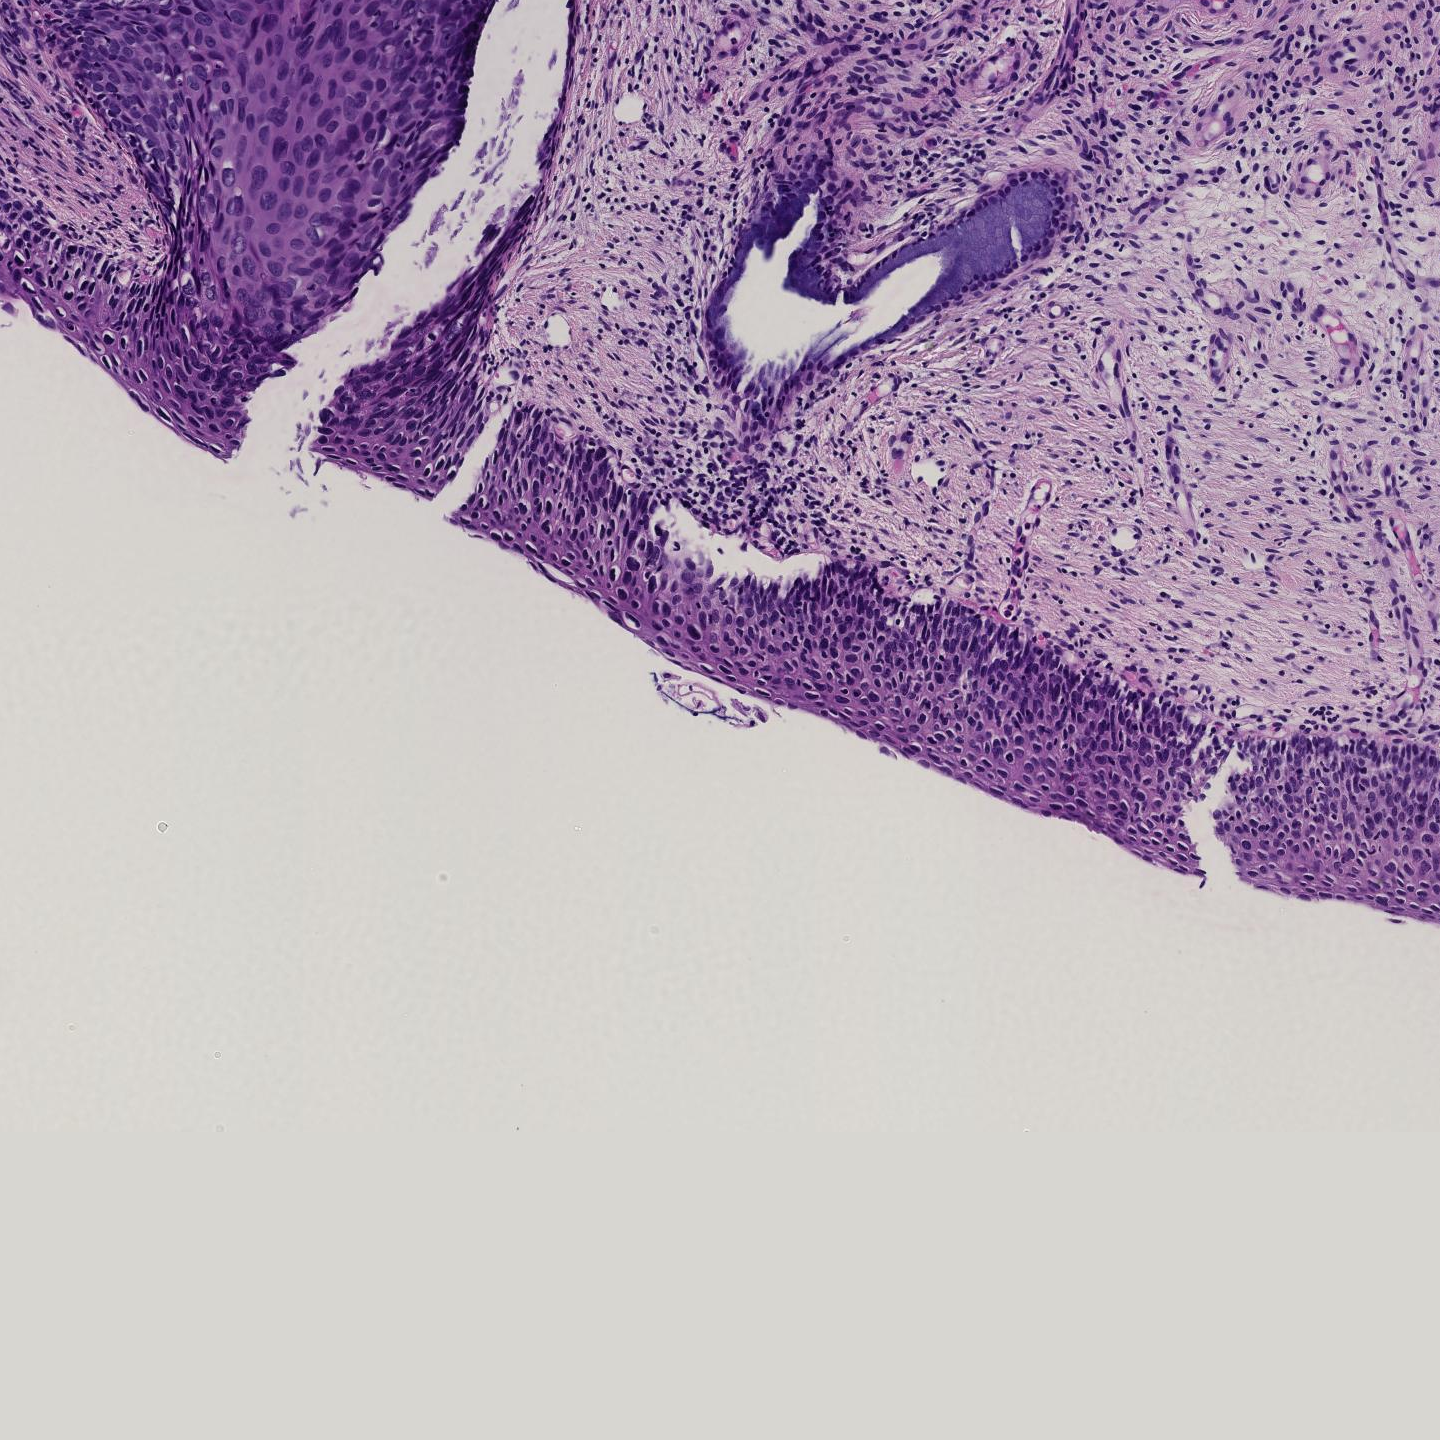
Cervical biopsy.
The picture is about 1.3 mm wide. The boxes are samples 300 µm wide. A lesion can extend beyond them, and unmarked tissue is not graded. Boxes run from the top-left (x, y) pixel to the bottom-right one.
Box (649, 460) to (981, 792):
HSIL (high-grade squamous intraepithelial lesion).
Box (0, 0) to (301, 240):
HSIL (high-grade squamous intraepithelial lesion).